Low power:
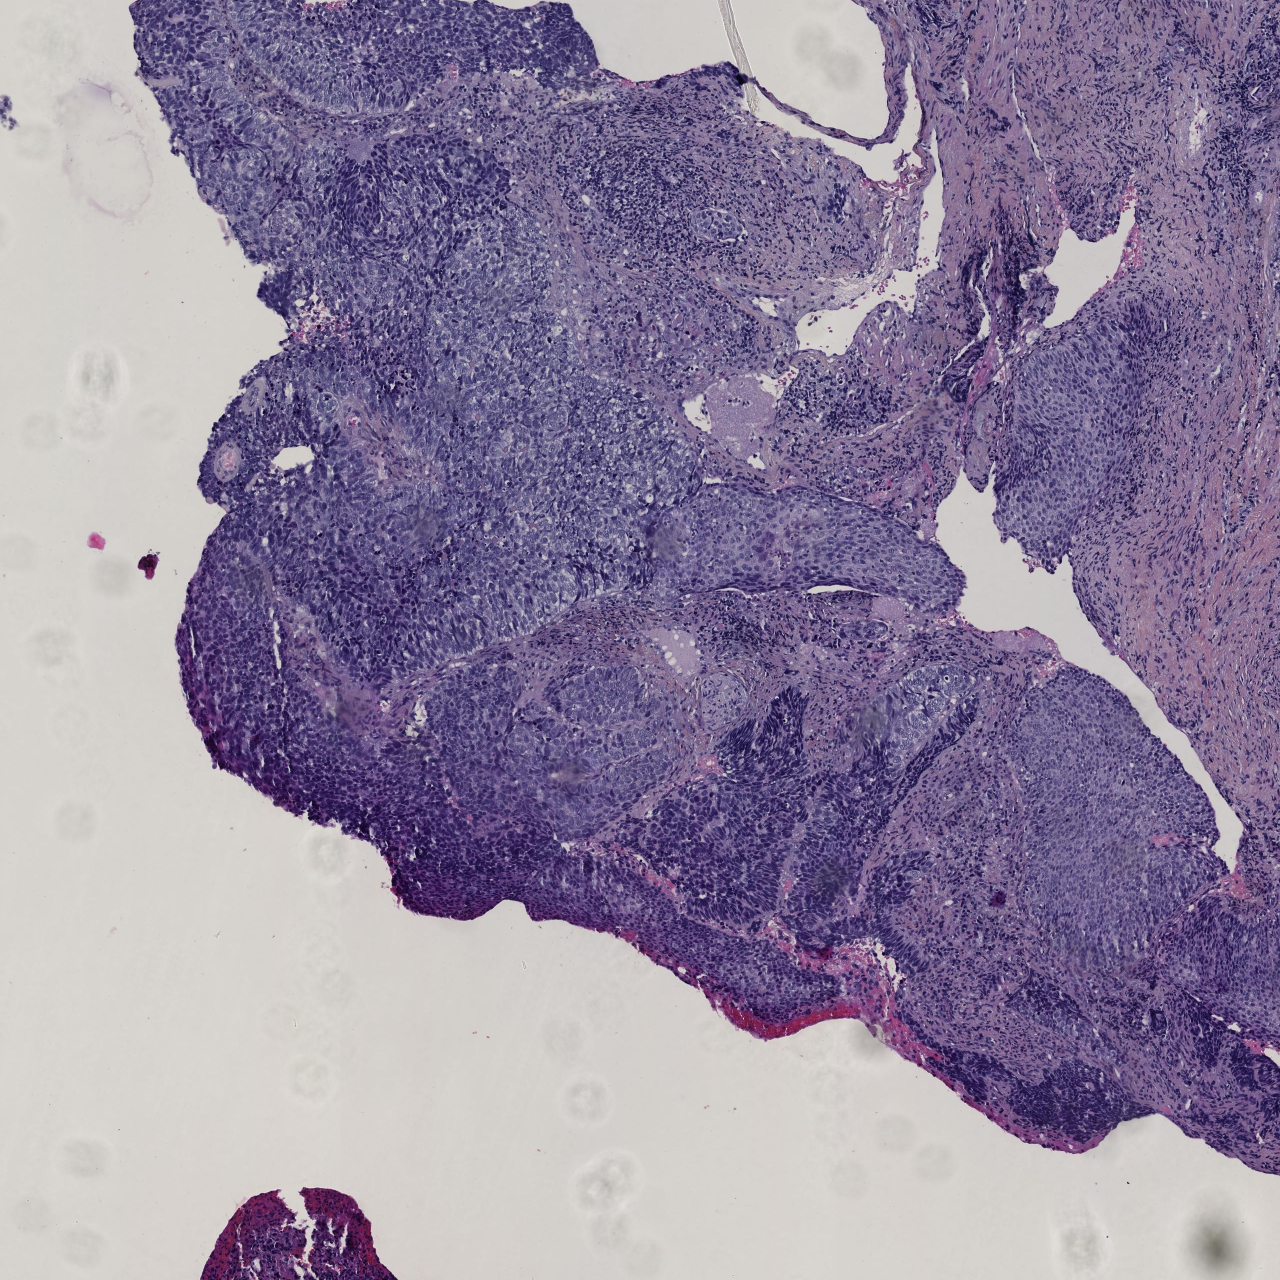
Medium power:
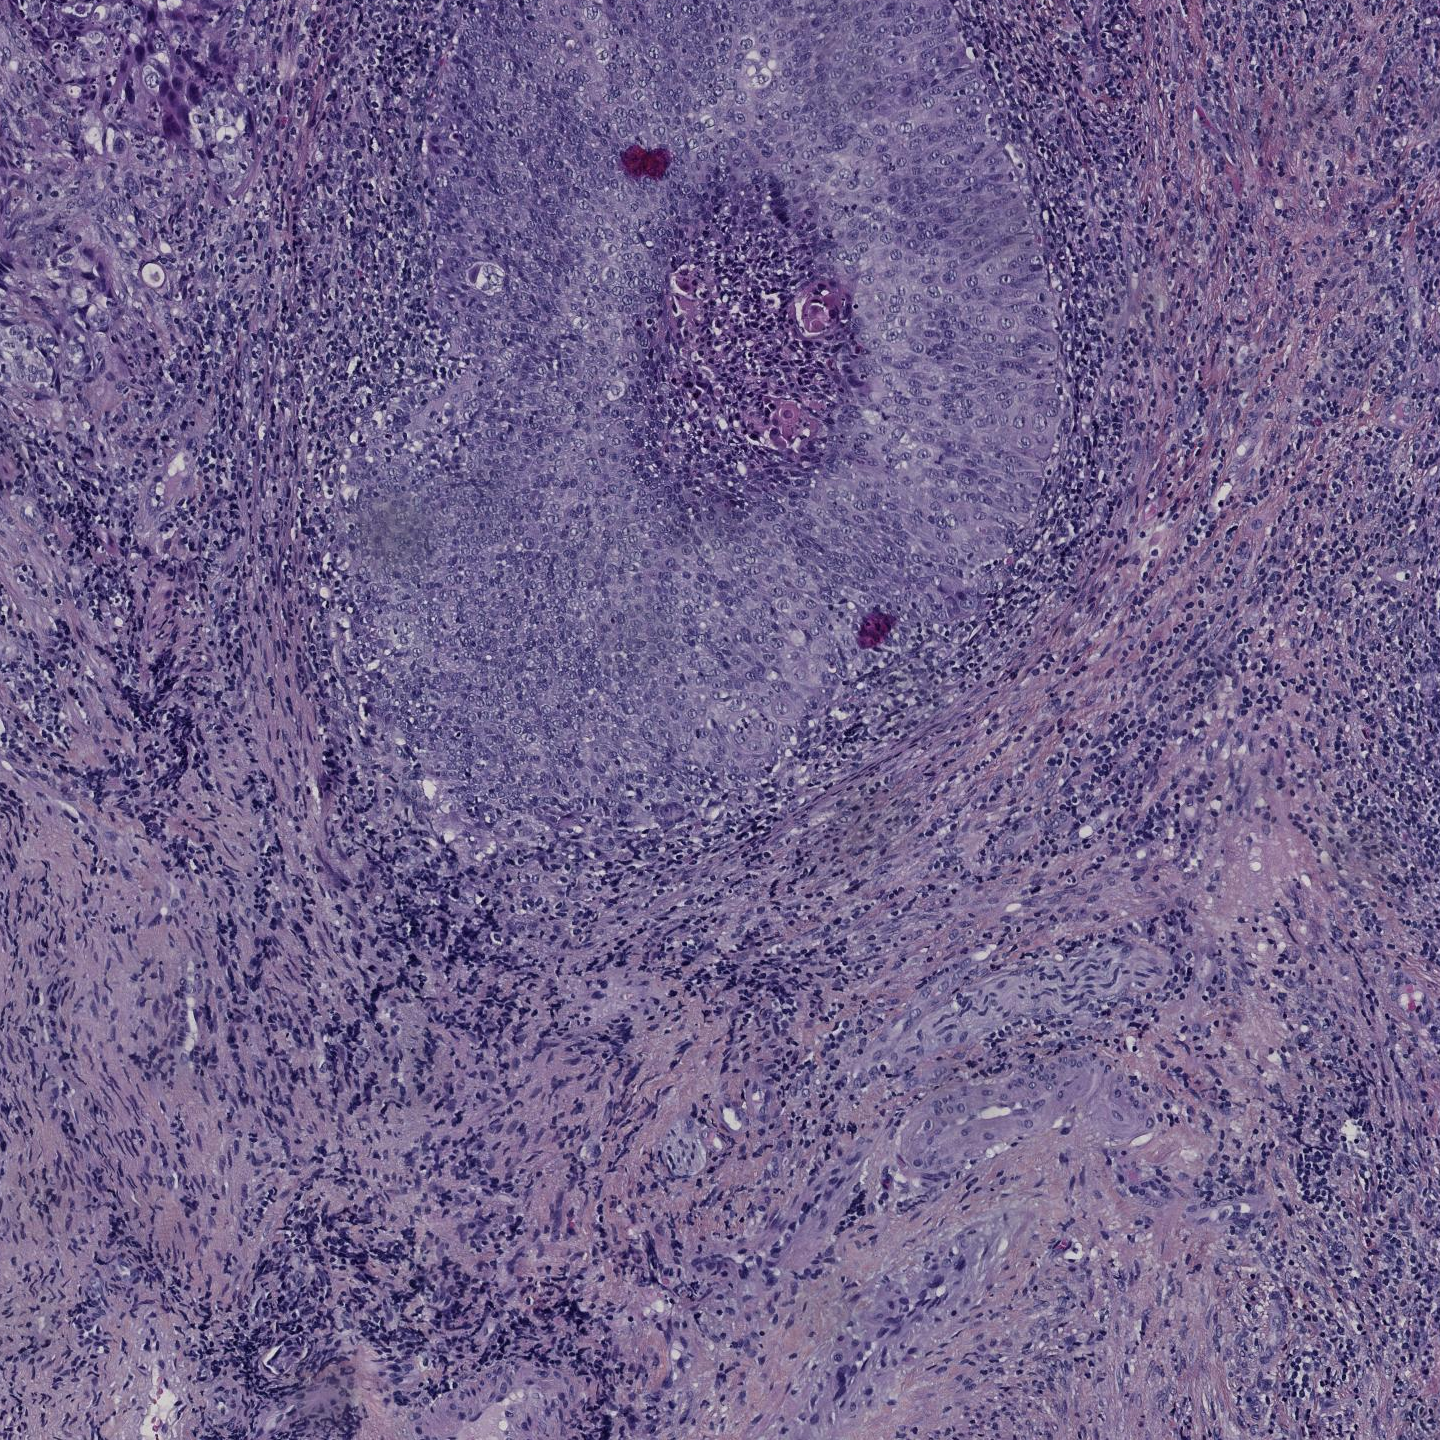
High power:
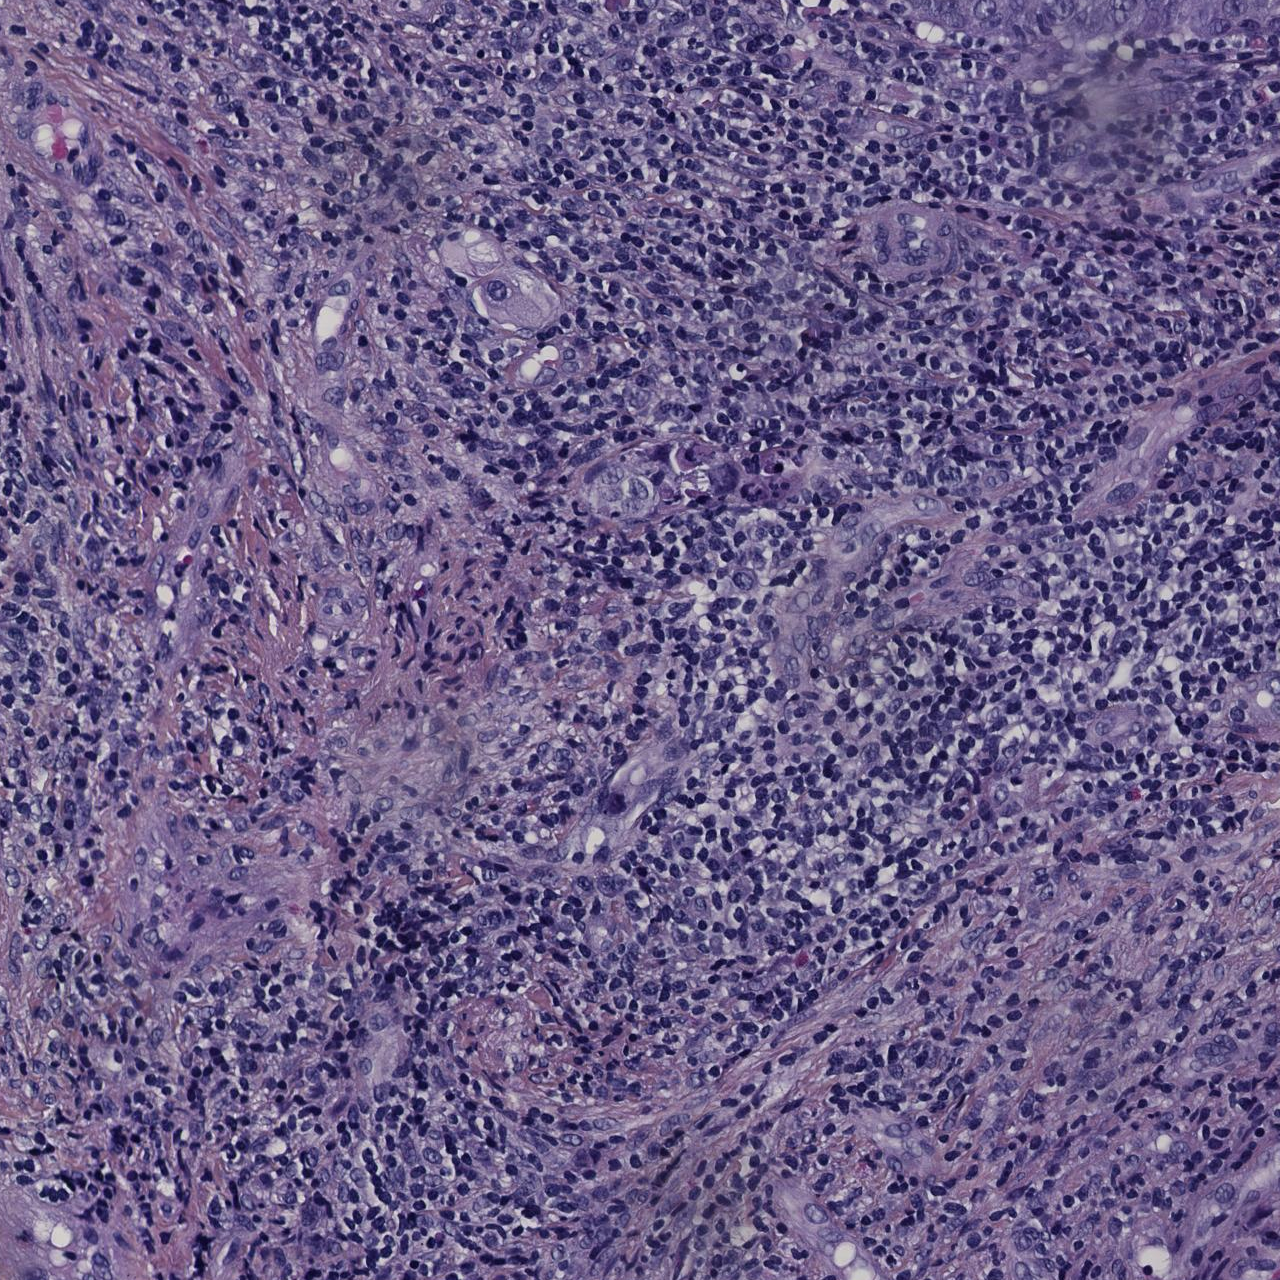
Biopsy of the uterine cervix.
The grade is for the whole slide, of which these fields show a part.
Slide grade: invasive cancer (squamous carcinoma).